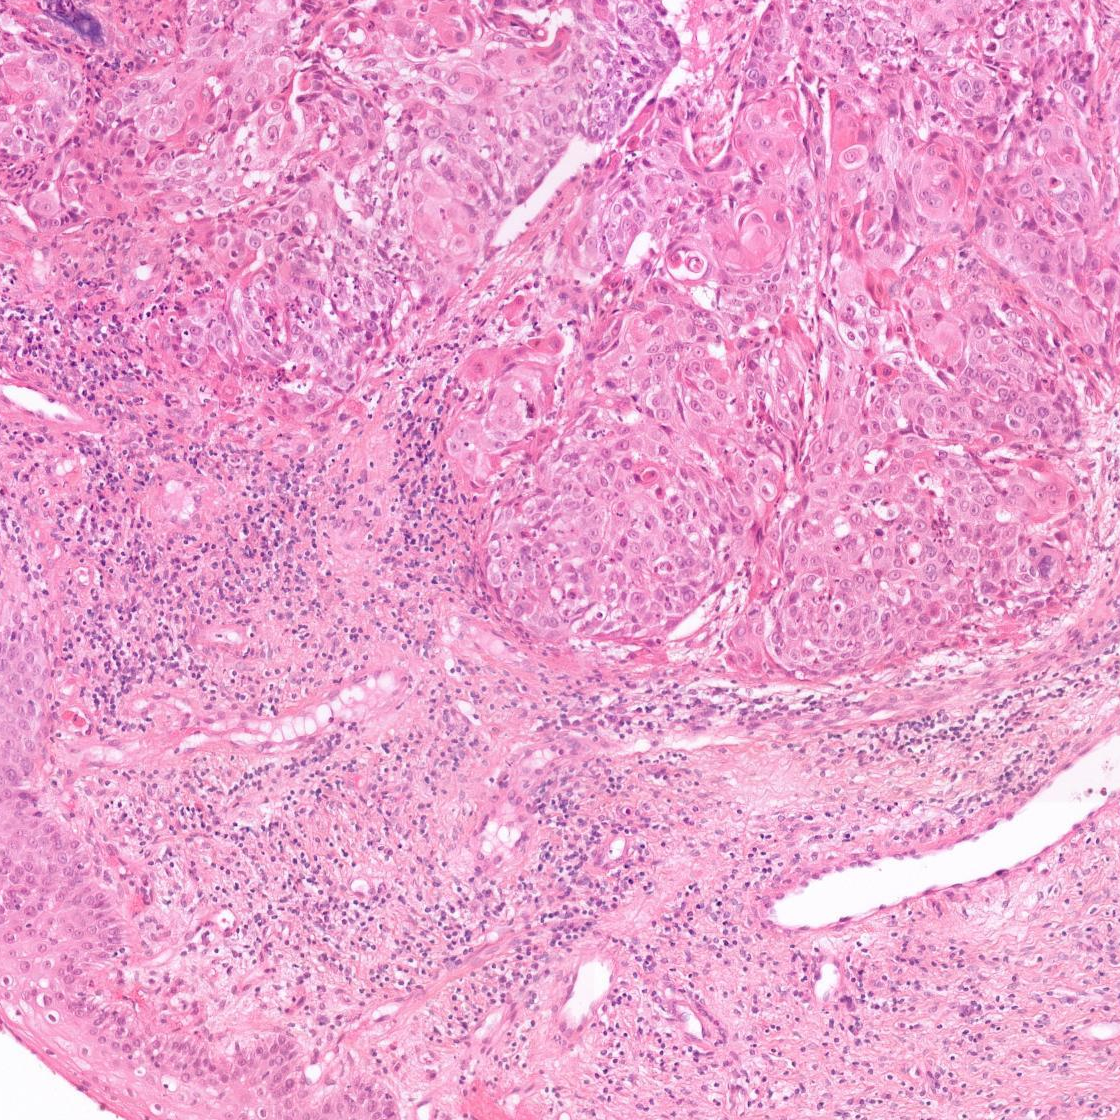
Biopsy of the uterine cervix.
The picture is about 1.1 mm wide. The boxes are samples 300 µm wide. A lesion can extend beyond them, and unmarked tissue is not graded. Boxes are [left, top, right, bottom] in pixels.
Invasive cancer (squamous carcinoma): [743, 145, 1053, 454]; [55, 353, 365, 662]